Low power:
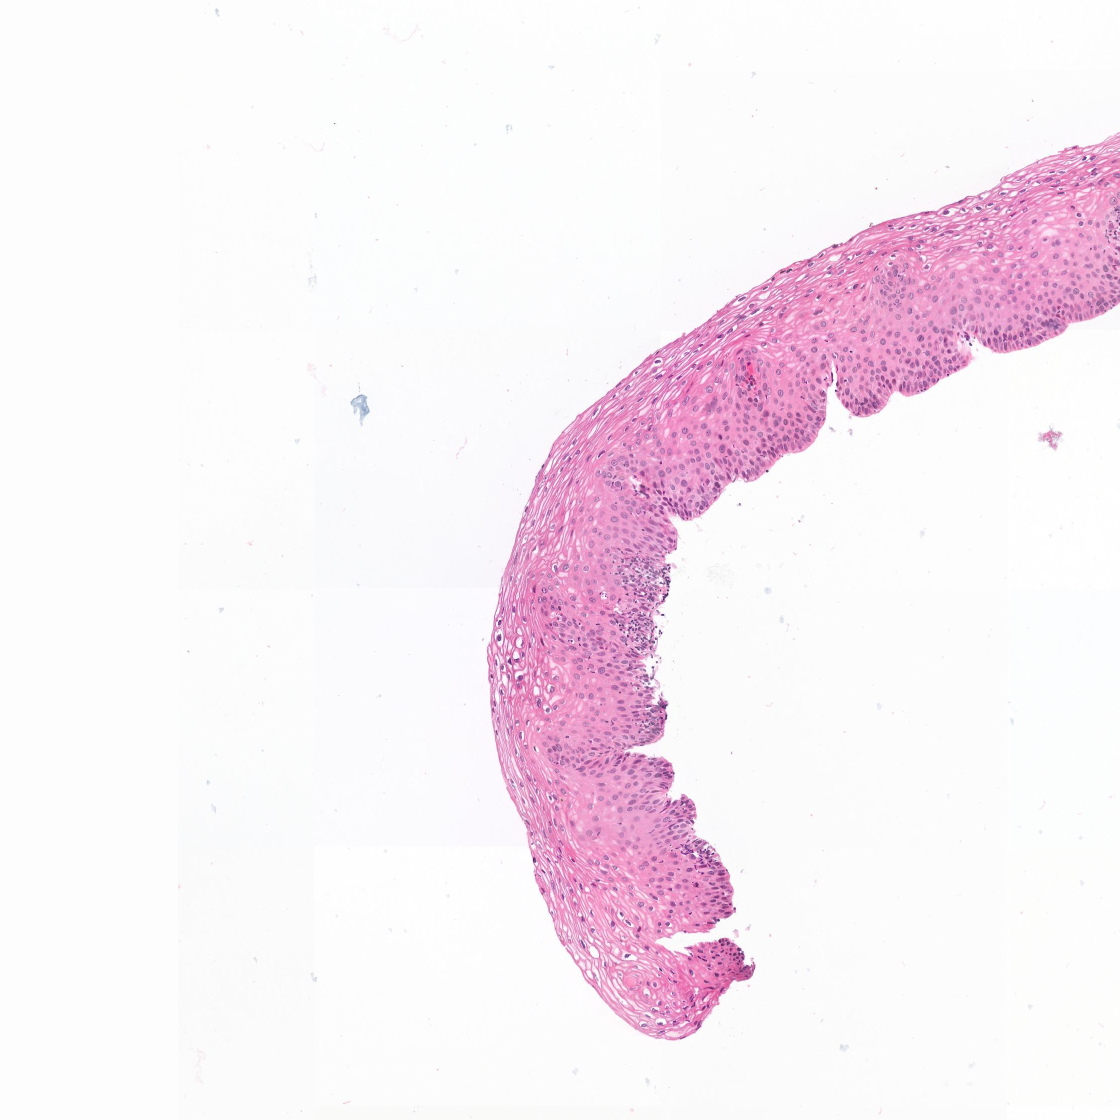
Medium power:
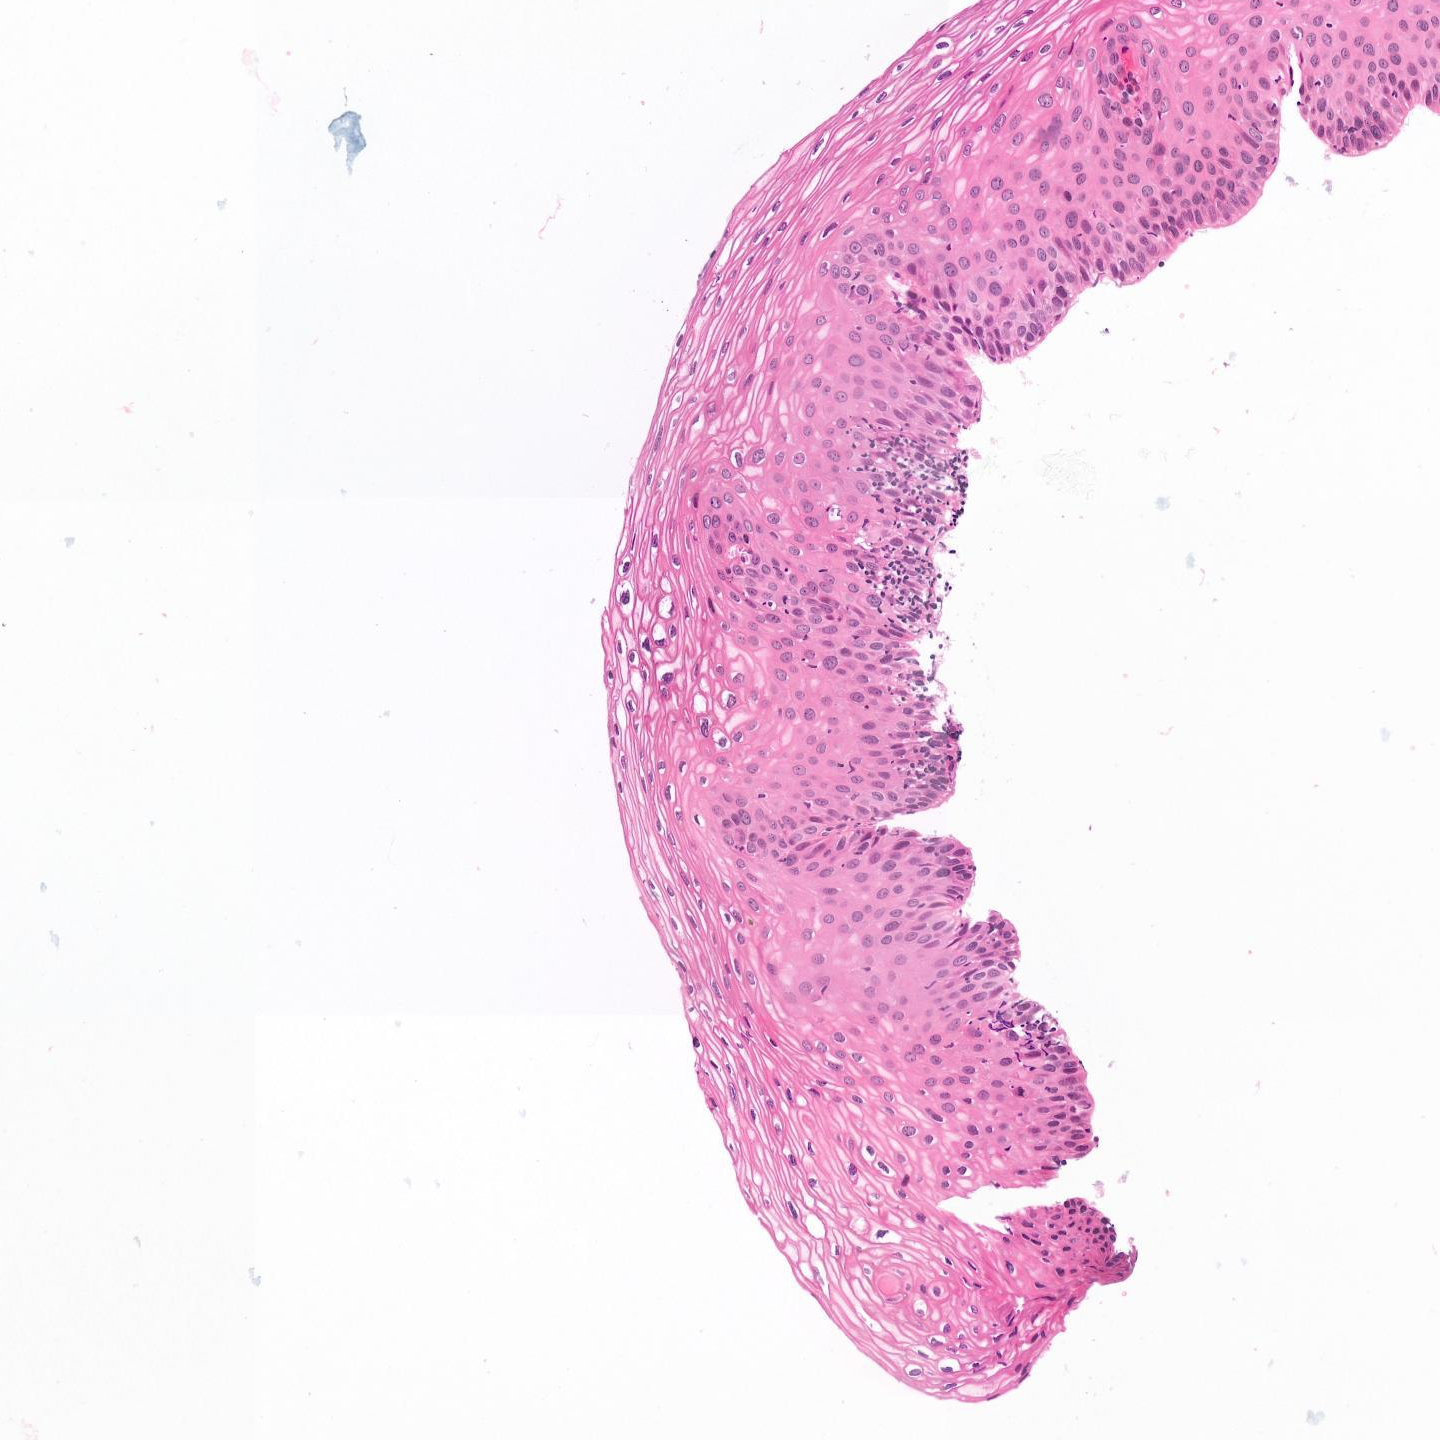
Cervical biopsy.
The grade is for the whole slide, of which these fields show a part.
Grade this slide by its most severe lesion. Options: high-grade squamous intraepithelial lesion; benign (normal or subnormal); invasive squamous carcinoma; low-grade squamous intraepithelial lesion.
Low-grade squamous intraepithelial lesion.